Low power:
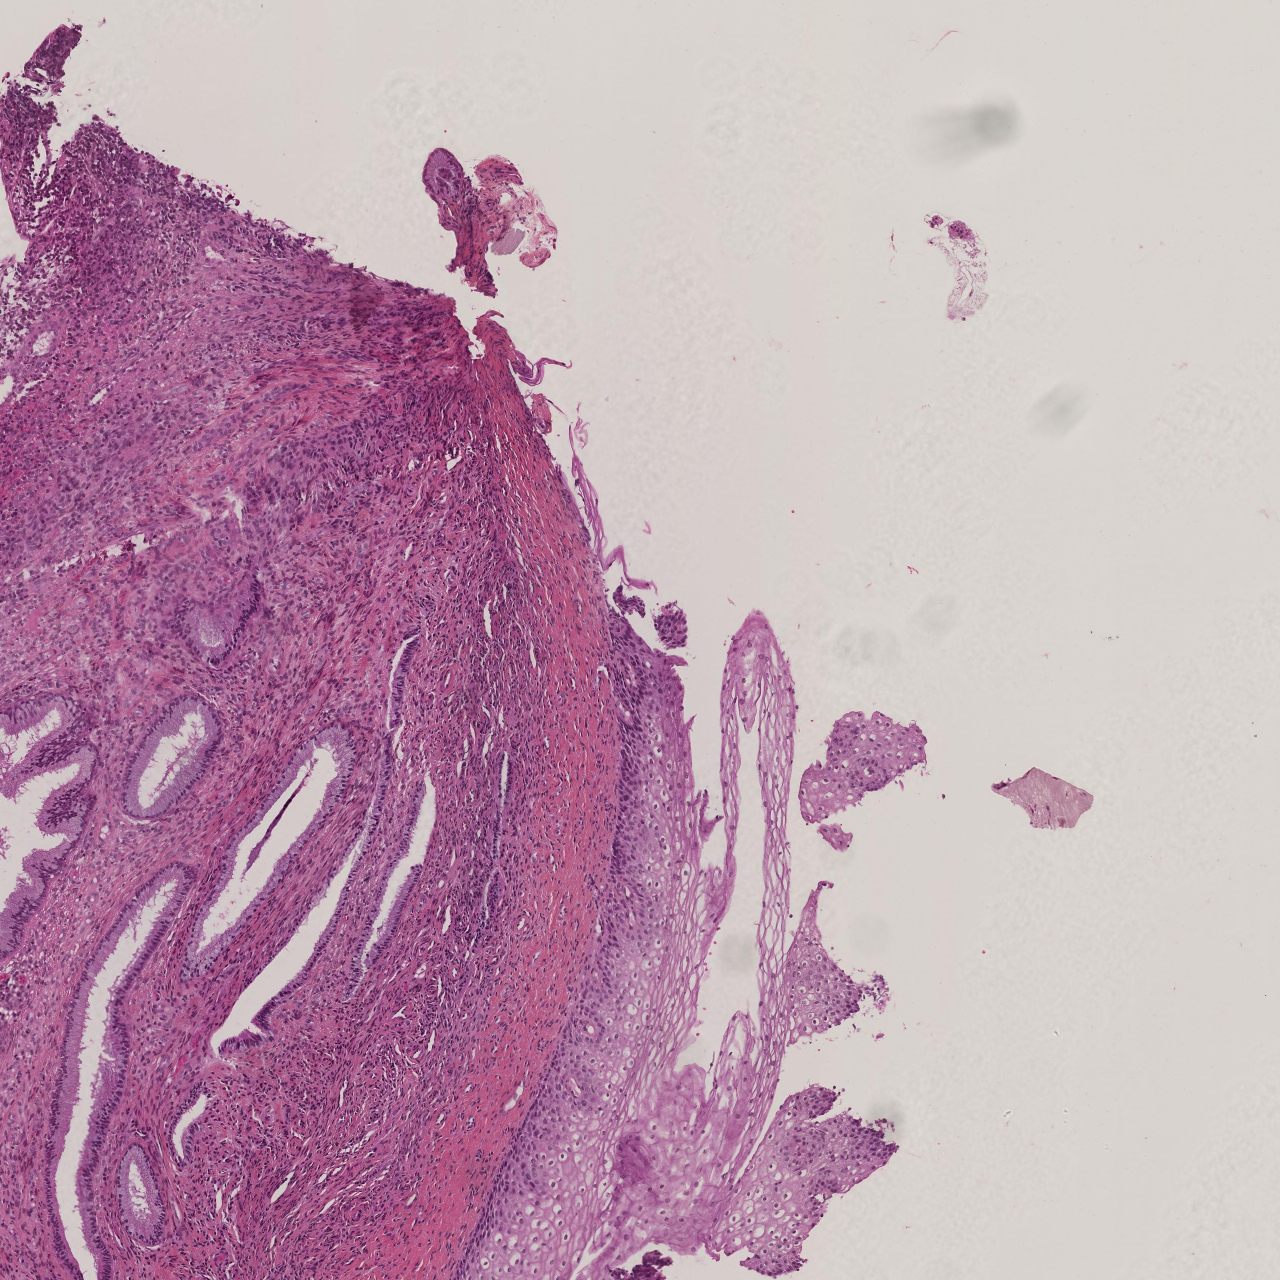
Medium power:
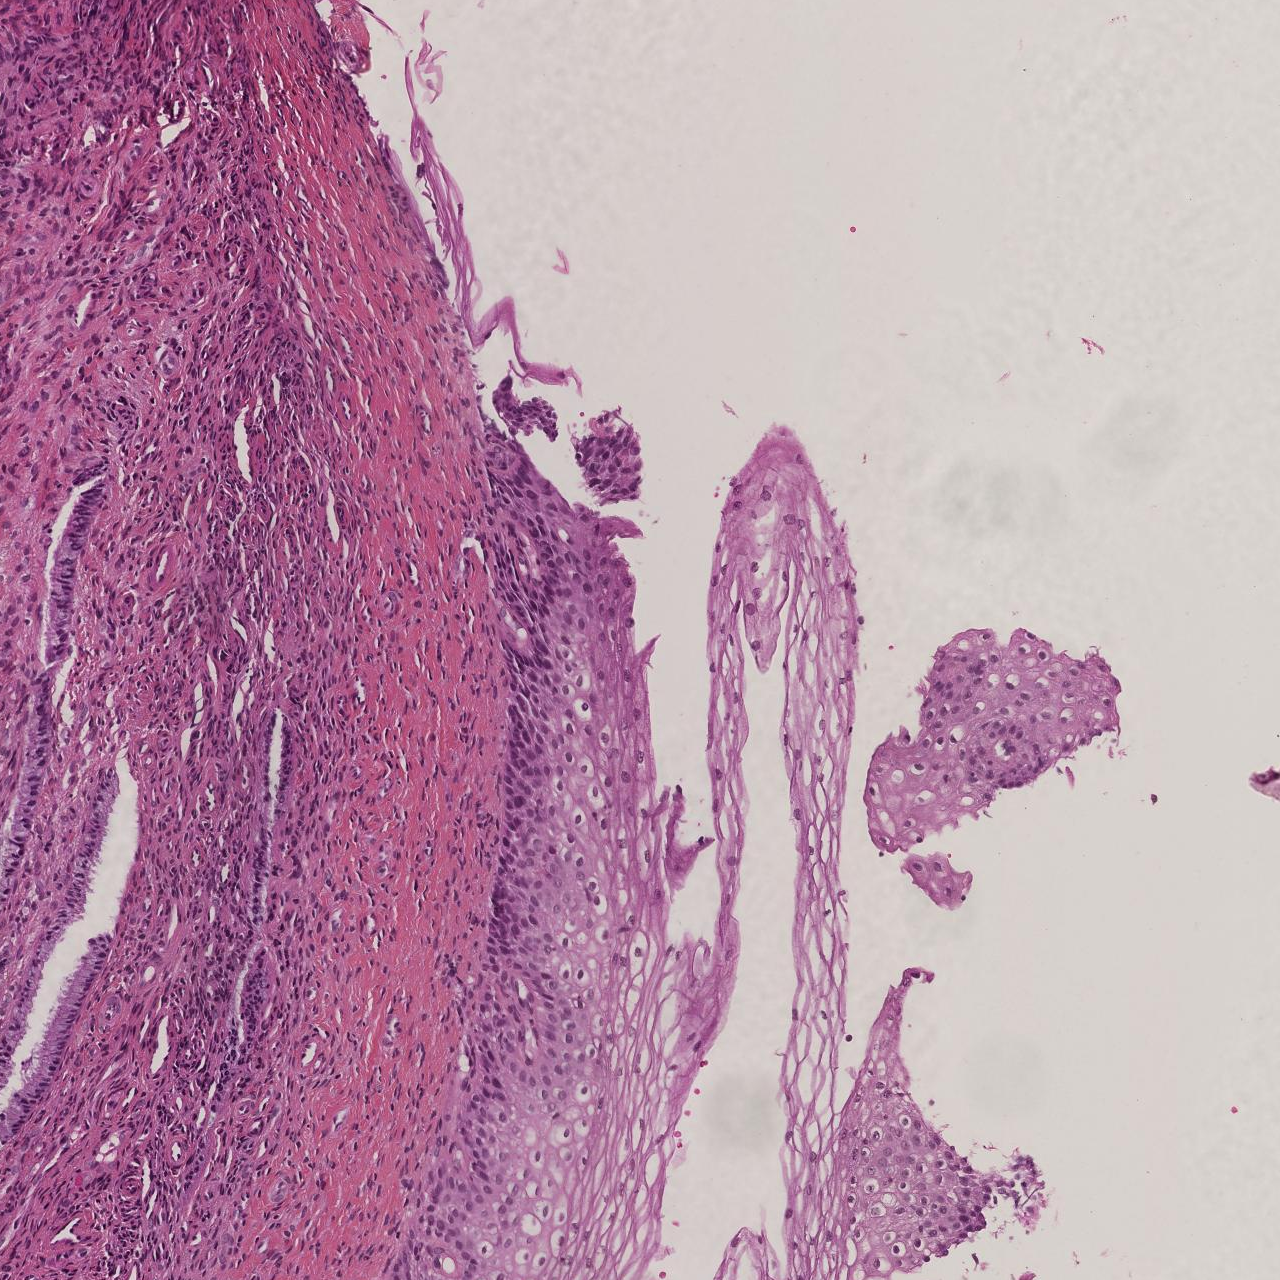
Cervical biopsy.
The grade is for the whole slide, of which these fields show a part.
Slide grade: benign (normal or subnormal).